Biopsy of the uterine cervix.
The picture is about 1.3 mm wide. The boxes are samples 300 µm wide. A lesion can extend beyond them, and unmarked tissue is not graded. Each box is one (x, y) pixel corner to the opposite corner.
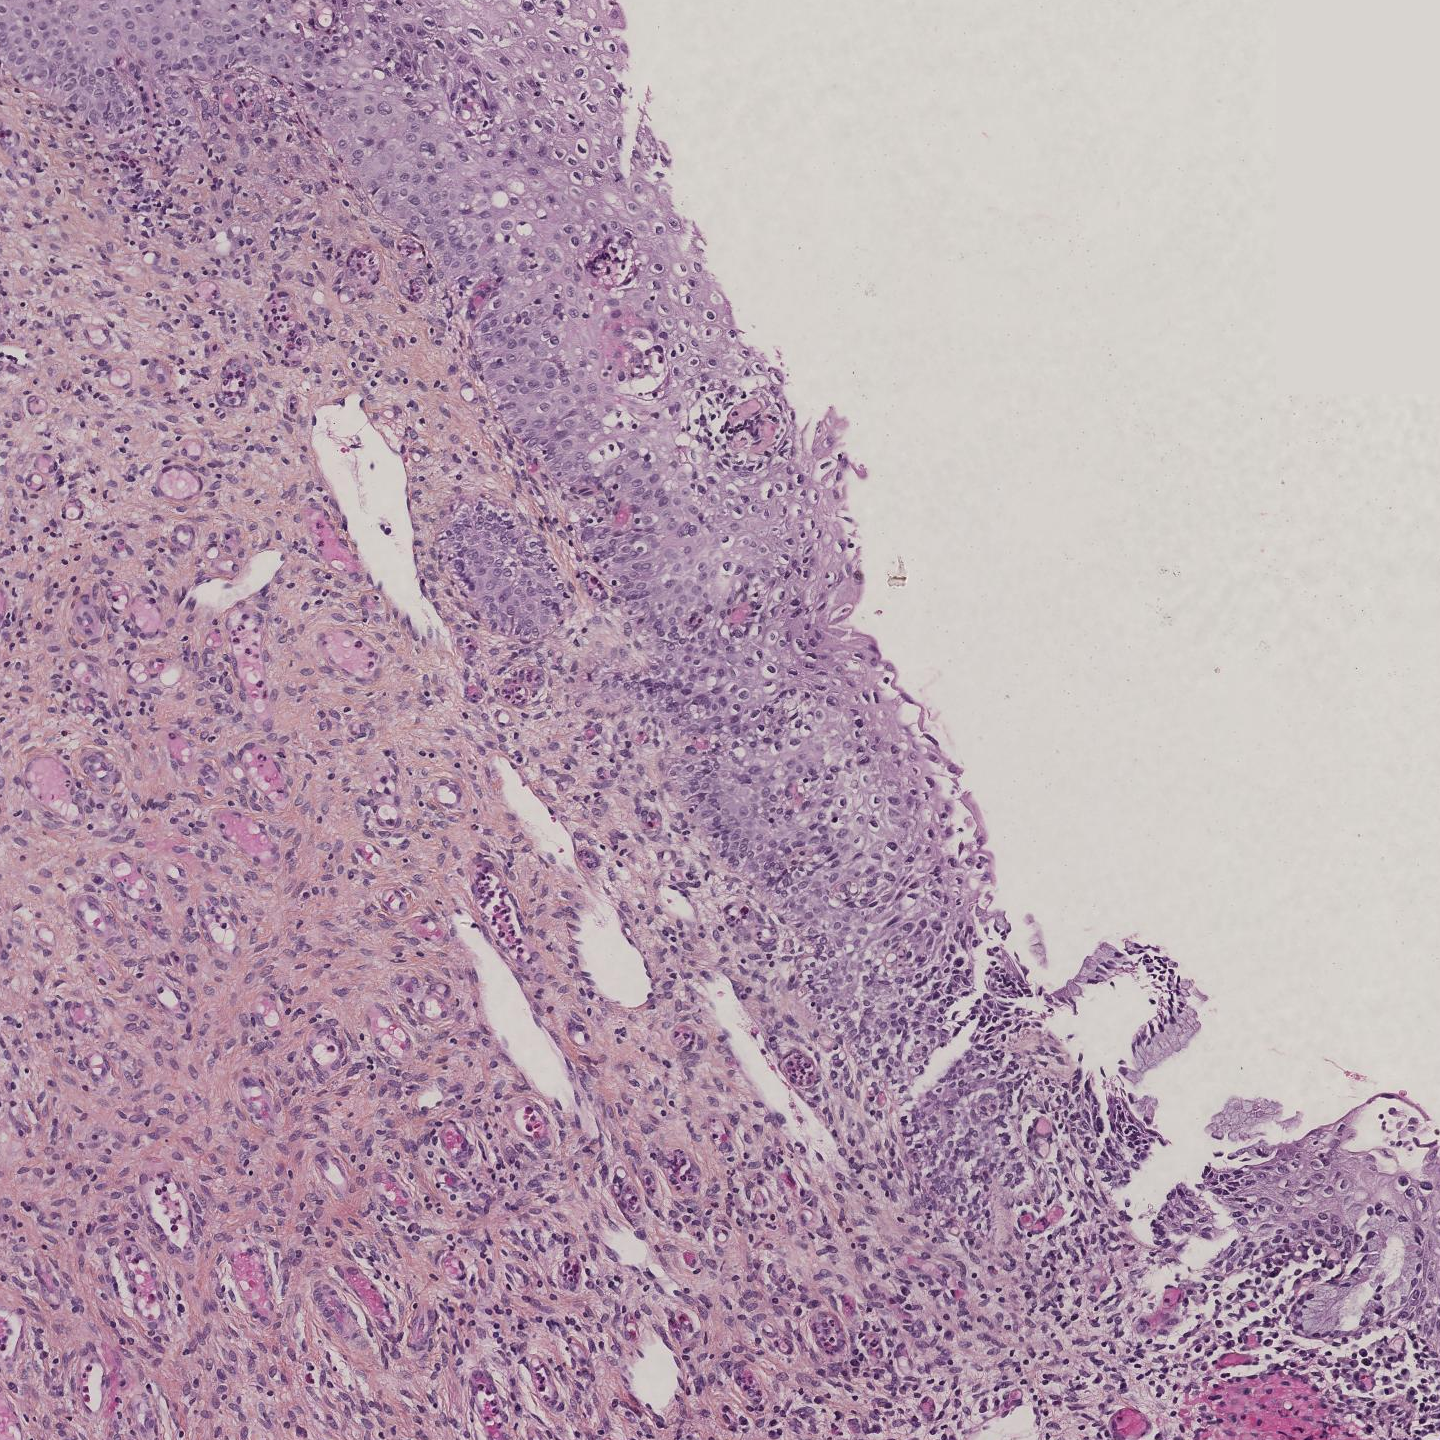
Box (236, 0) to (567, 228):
LSIL (low-grade squamous intraepithelial lesion).
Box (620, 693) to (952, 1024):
LSIL (low-grade squamous intraepithelial lesion).
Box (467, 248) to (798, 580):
LSIL (low-grade squamous intraepithelial lesion).